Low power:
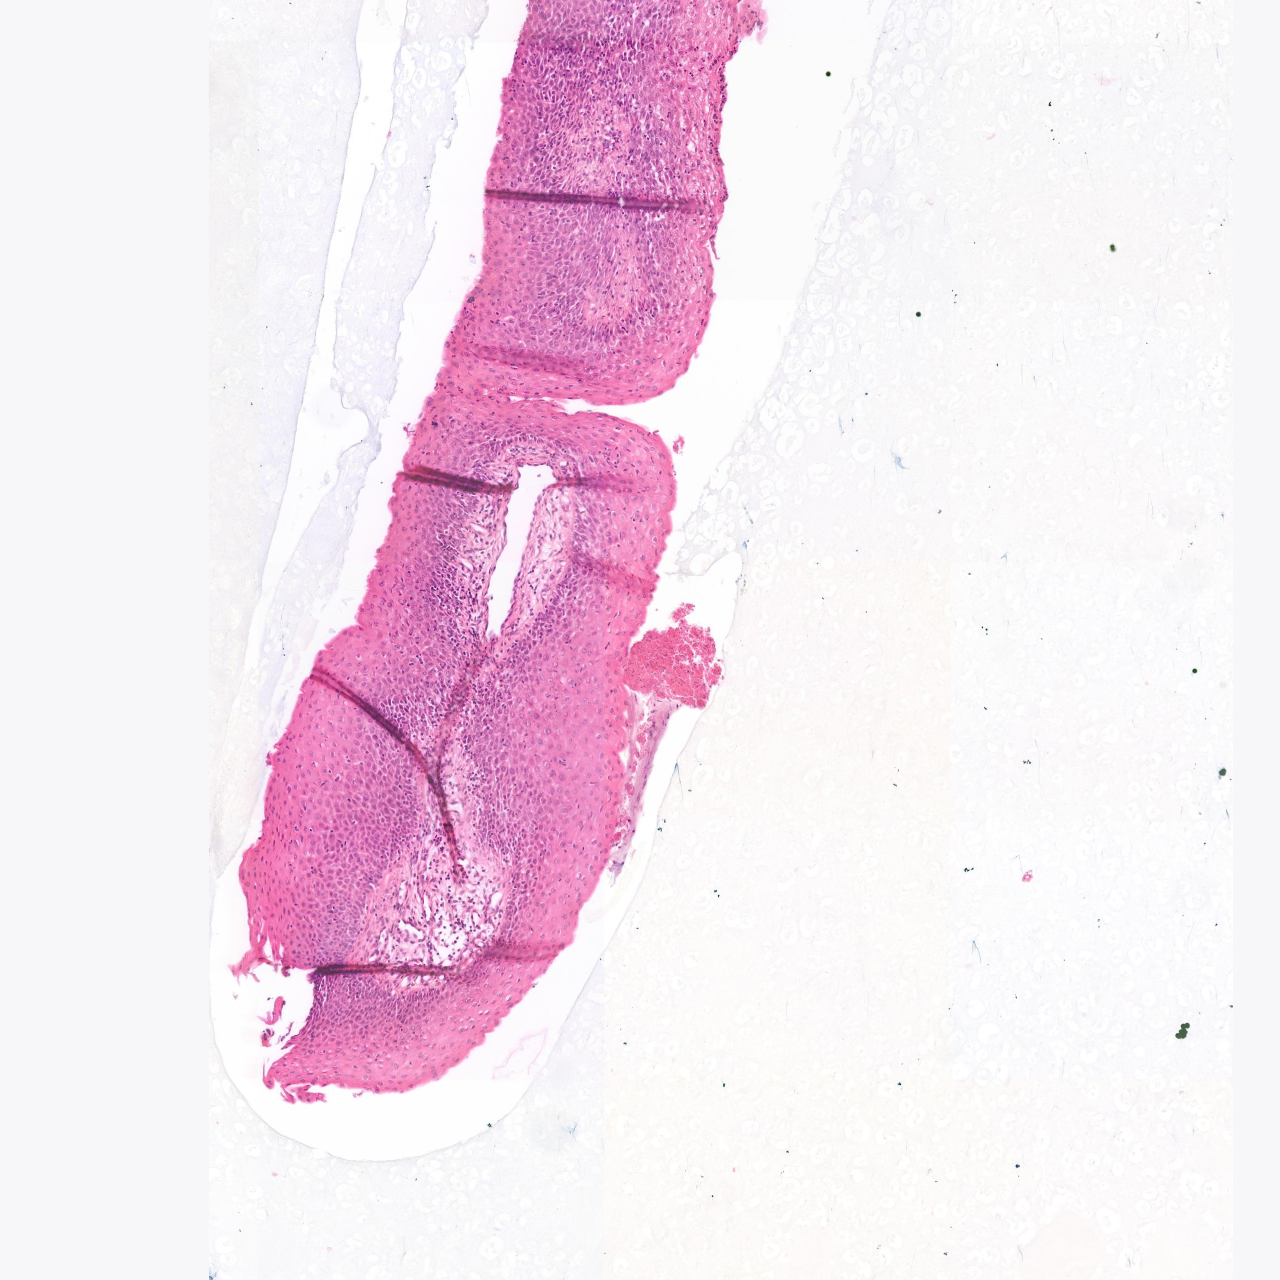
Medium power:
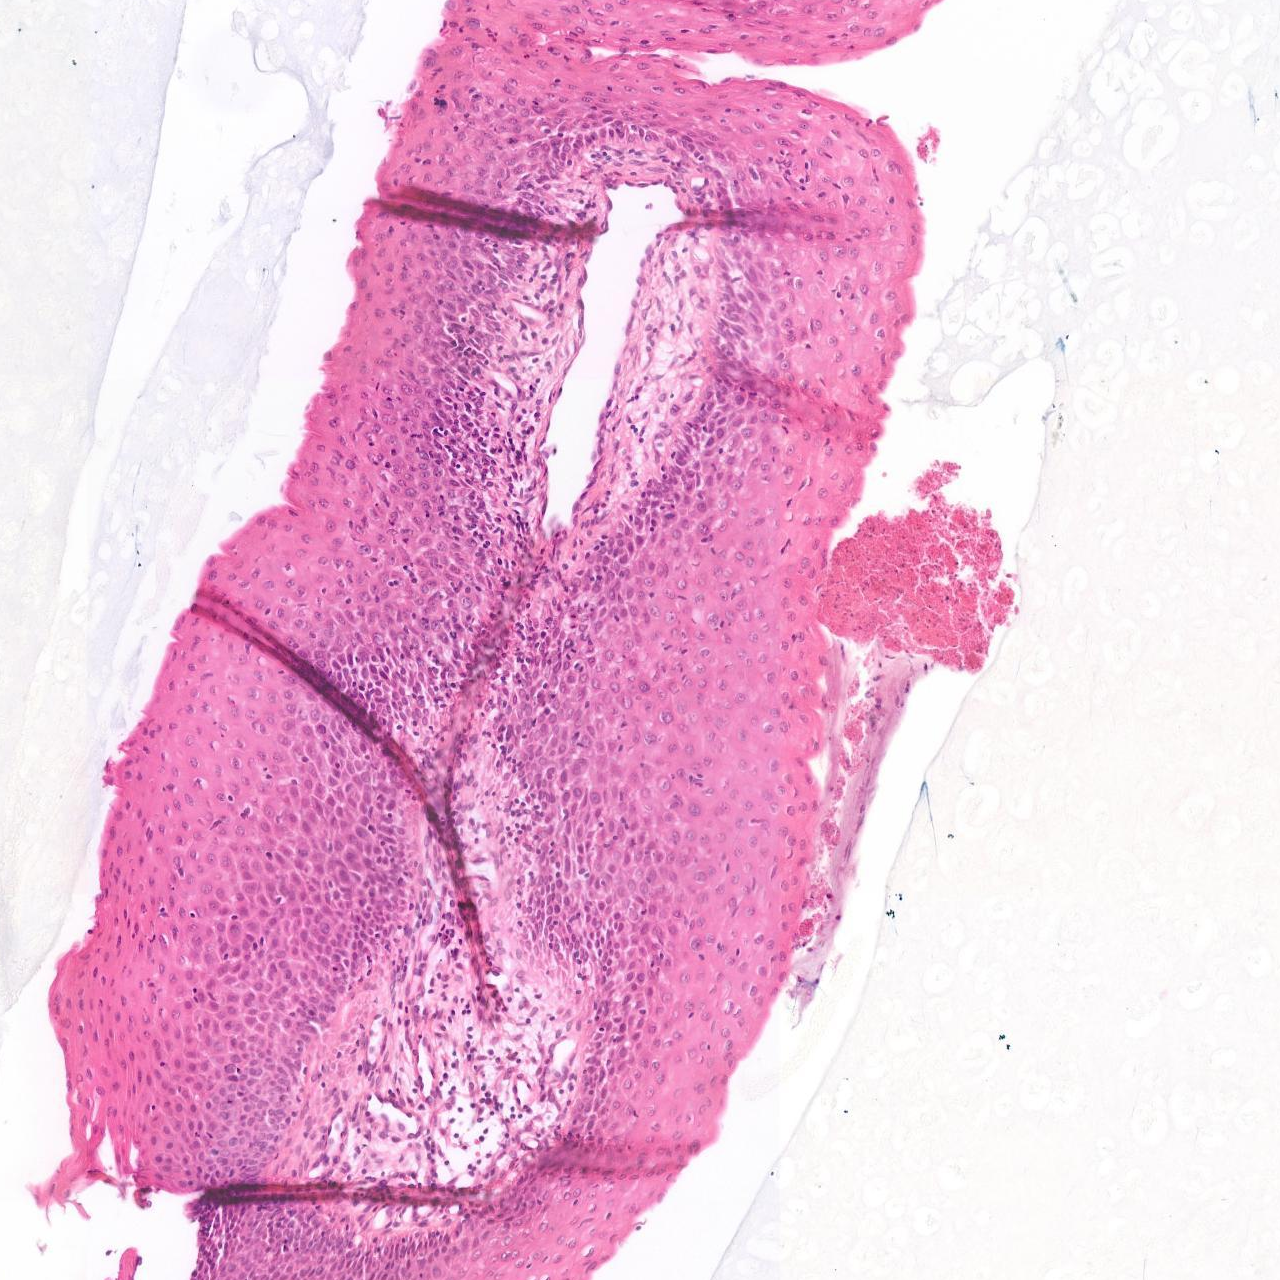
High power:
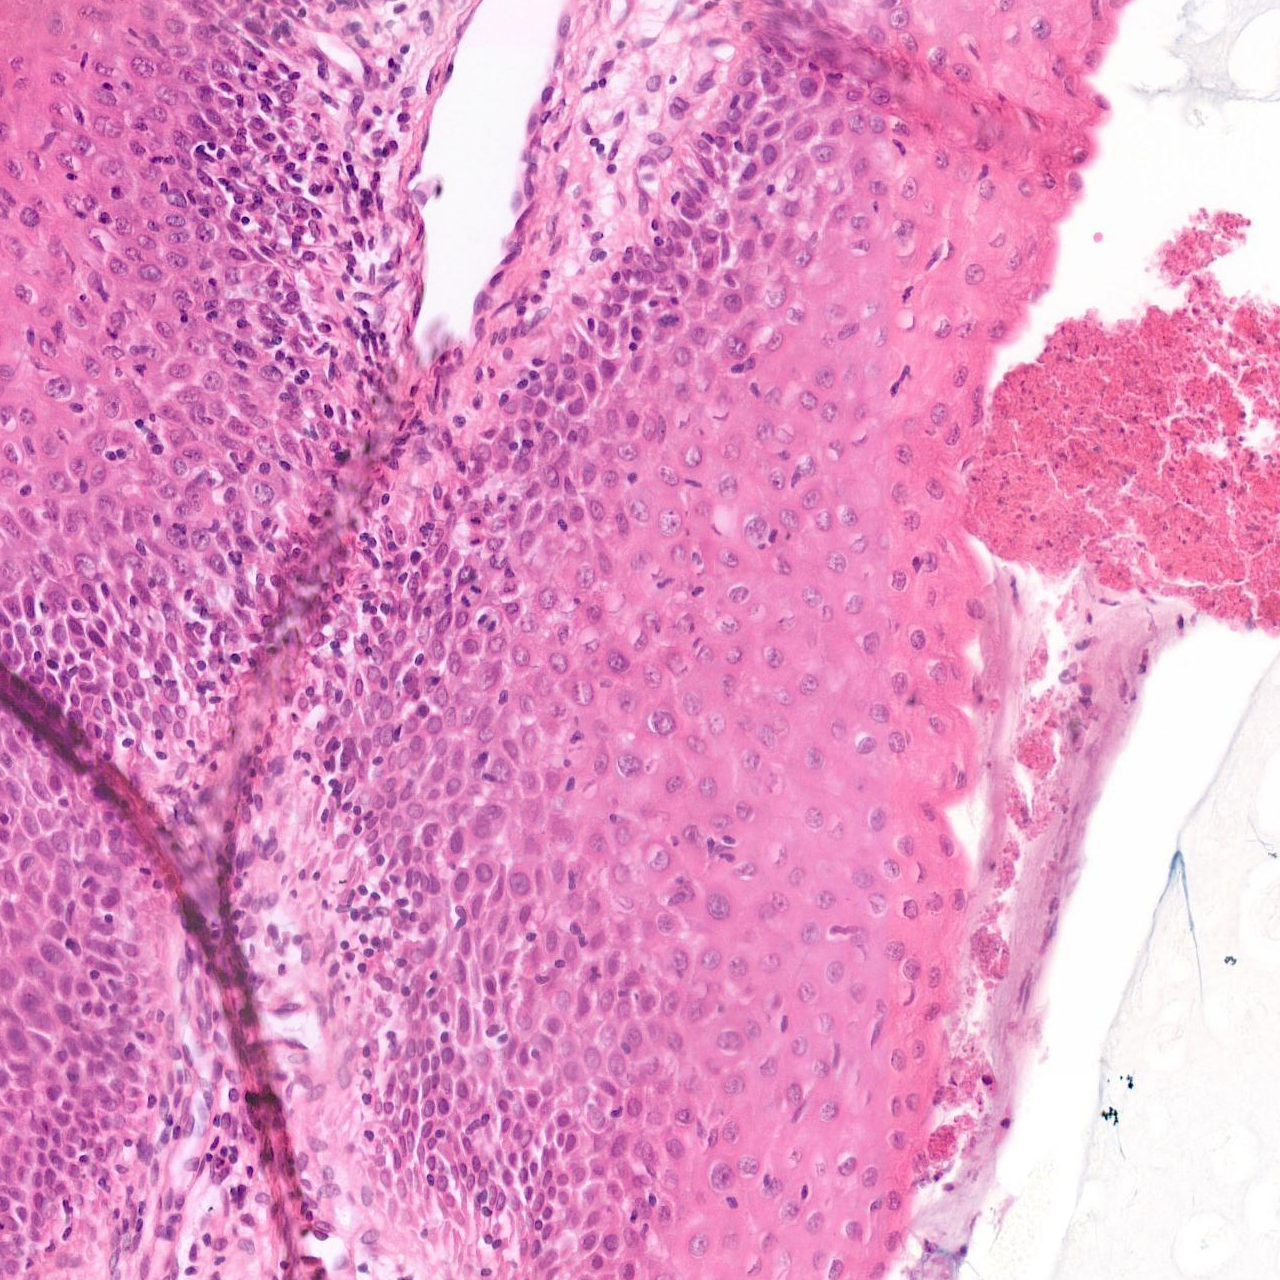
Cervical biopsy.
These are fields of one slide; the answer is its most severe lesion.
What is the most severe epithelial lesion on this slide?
Benign.